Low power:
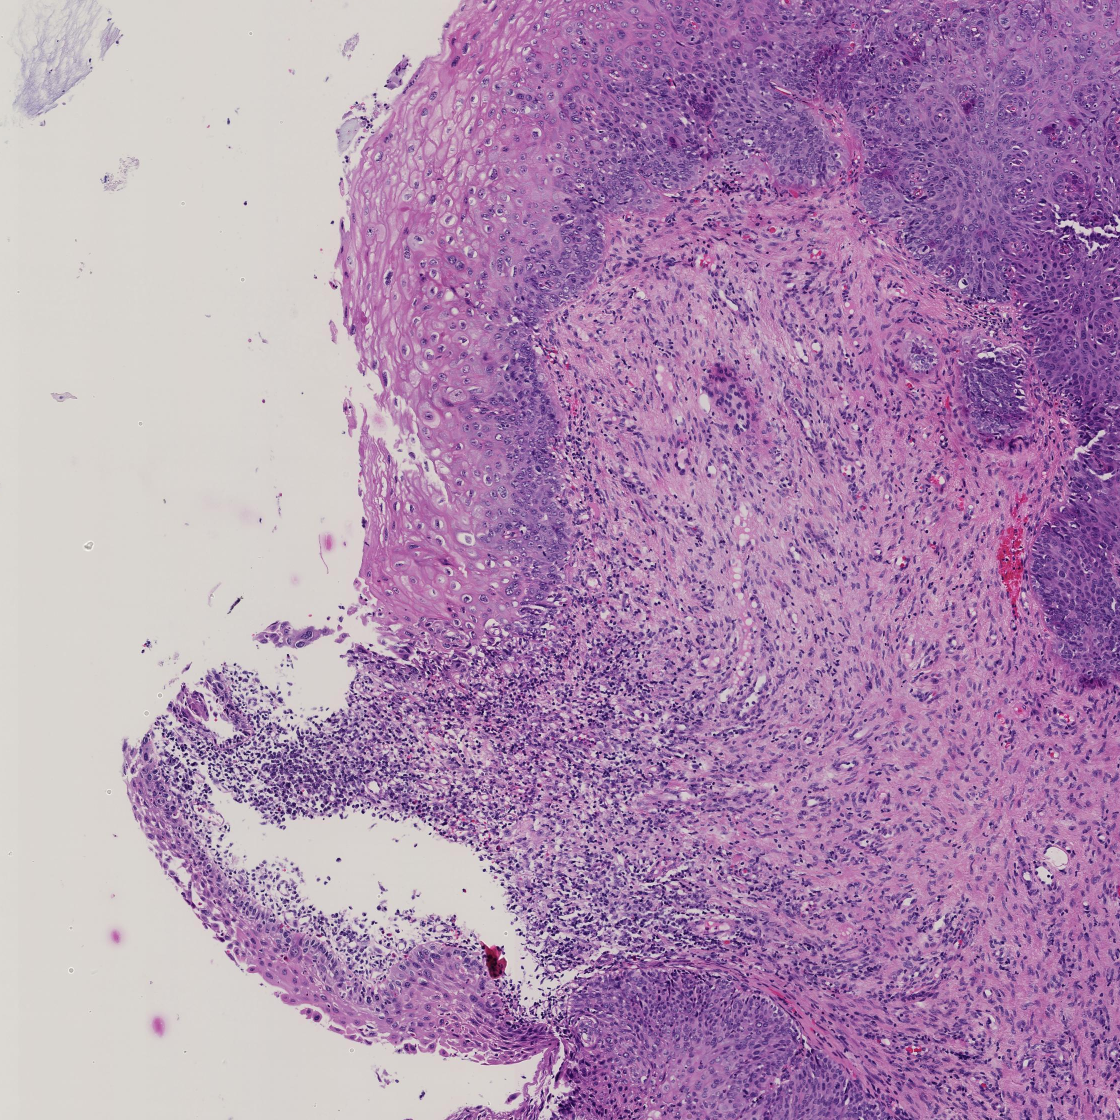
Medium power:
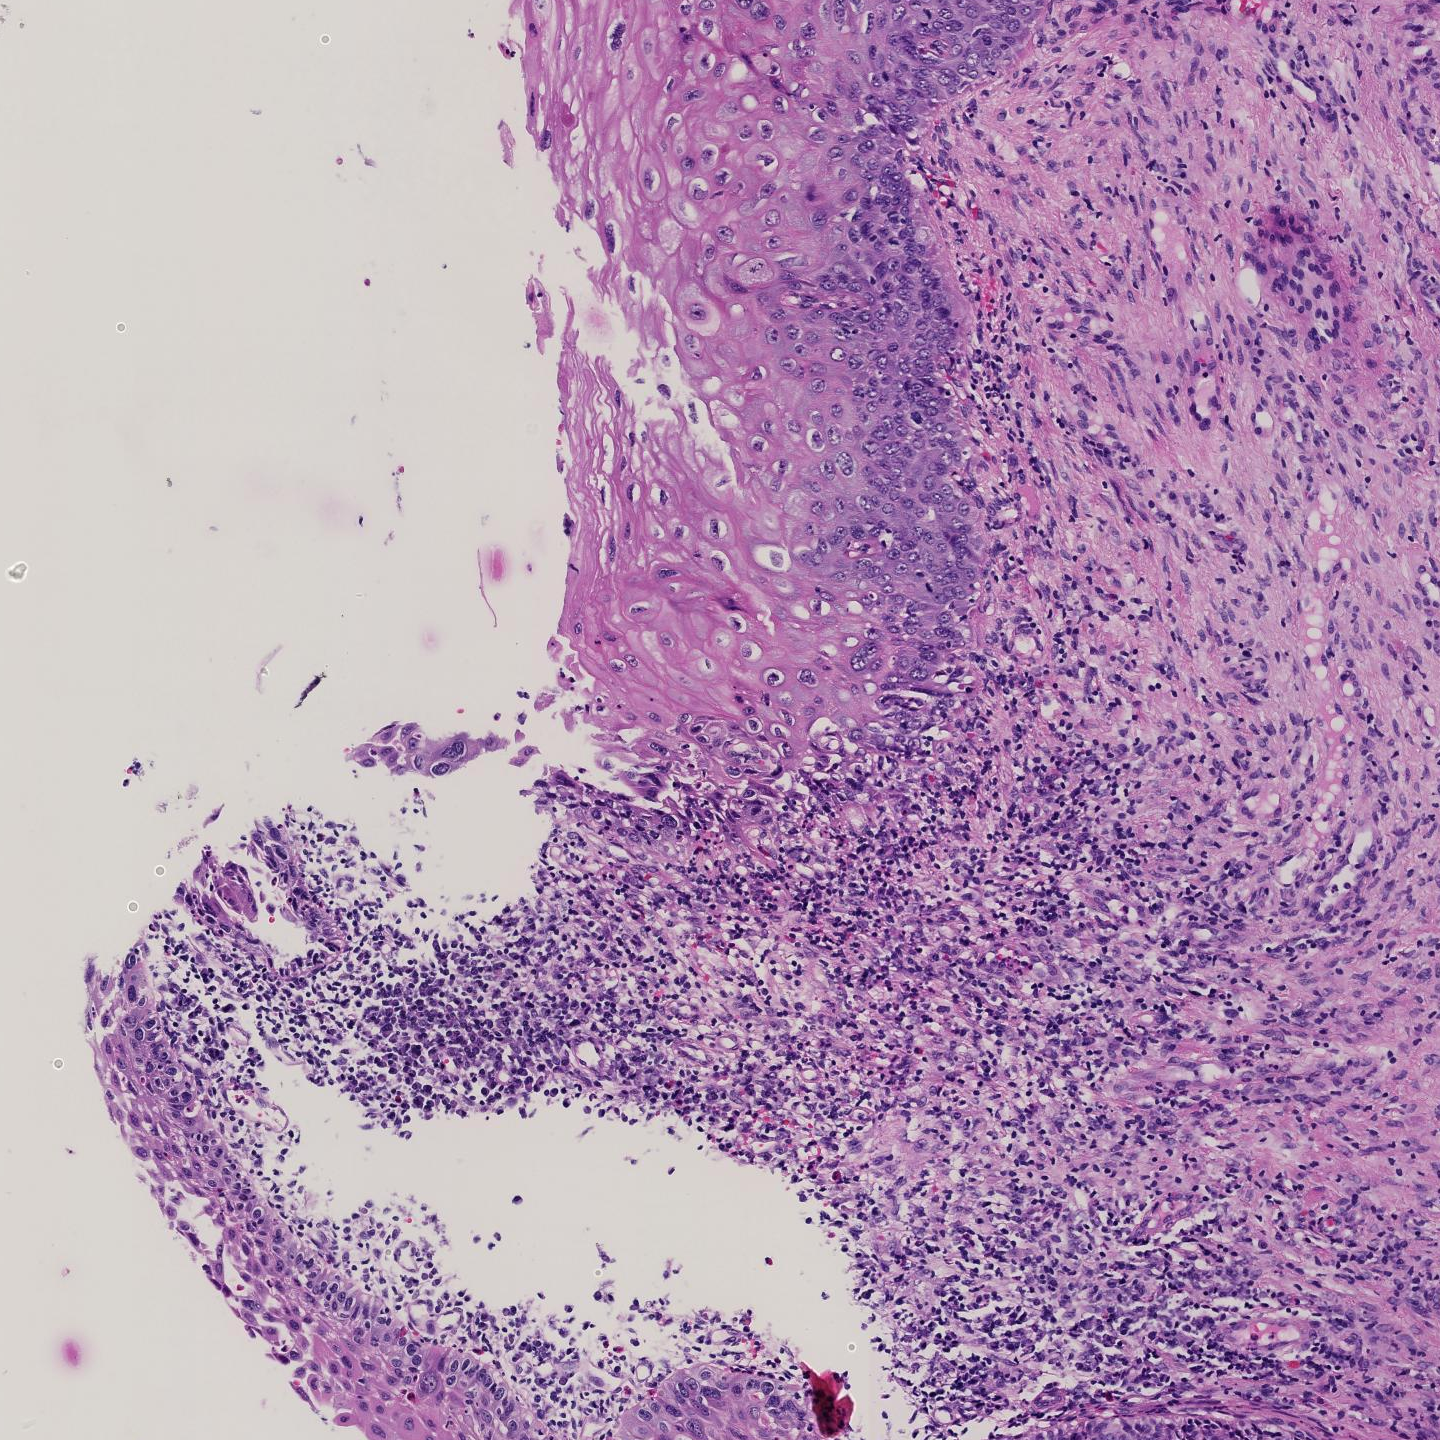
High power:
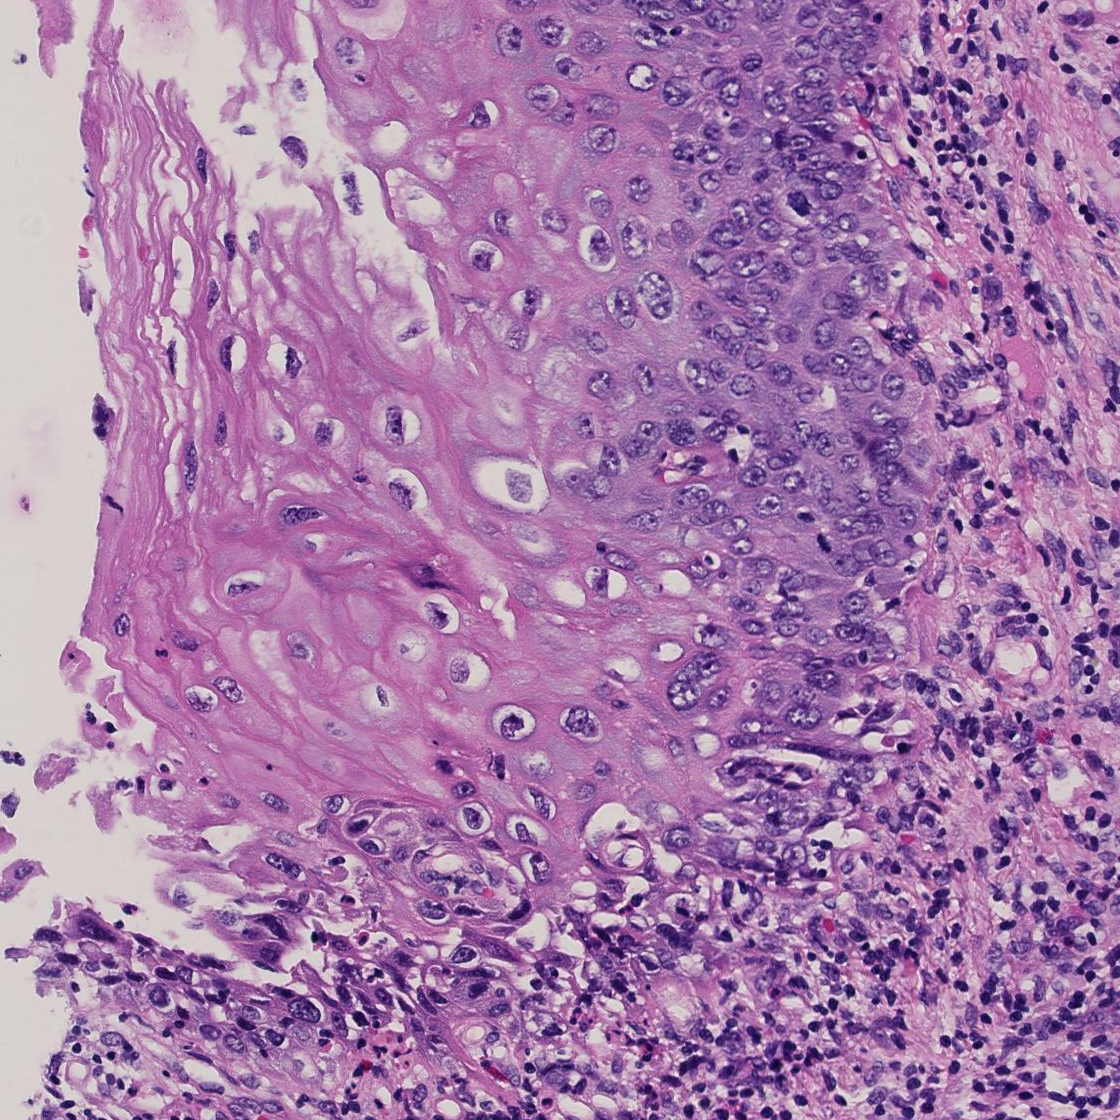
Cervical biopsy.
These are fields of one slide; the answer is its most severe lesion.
Slide grade: LSIL (low-grade squamous intraepithelial lesion).